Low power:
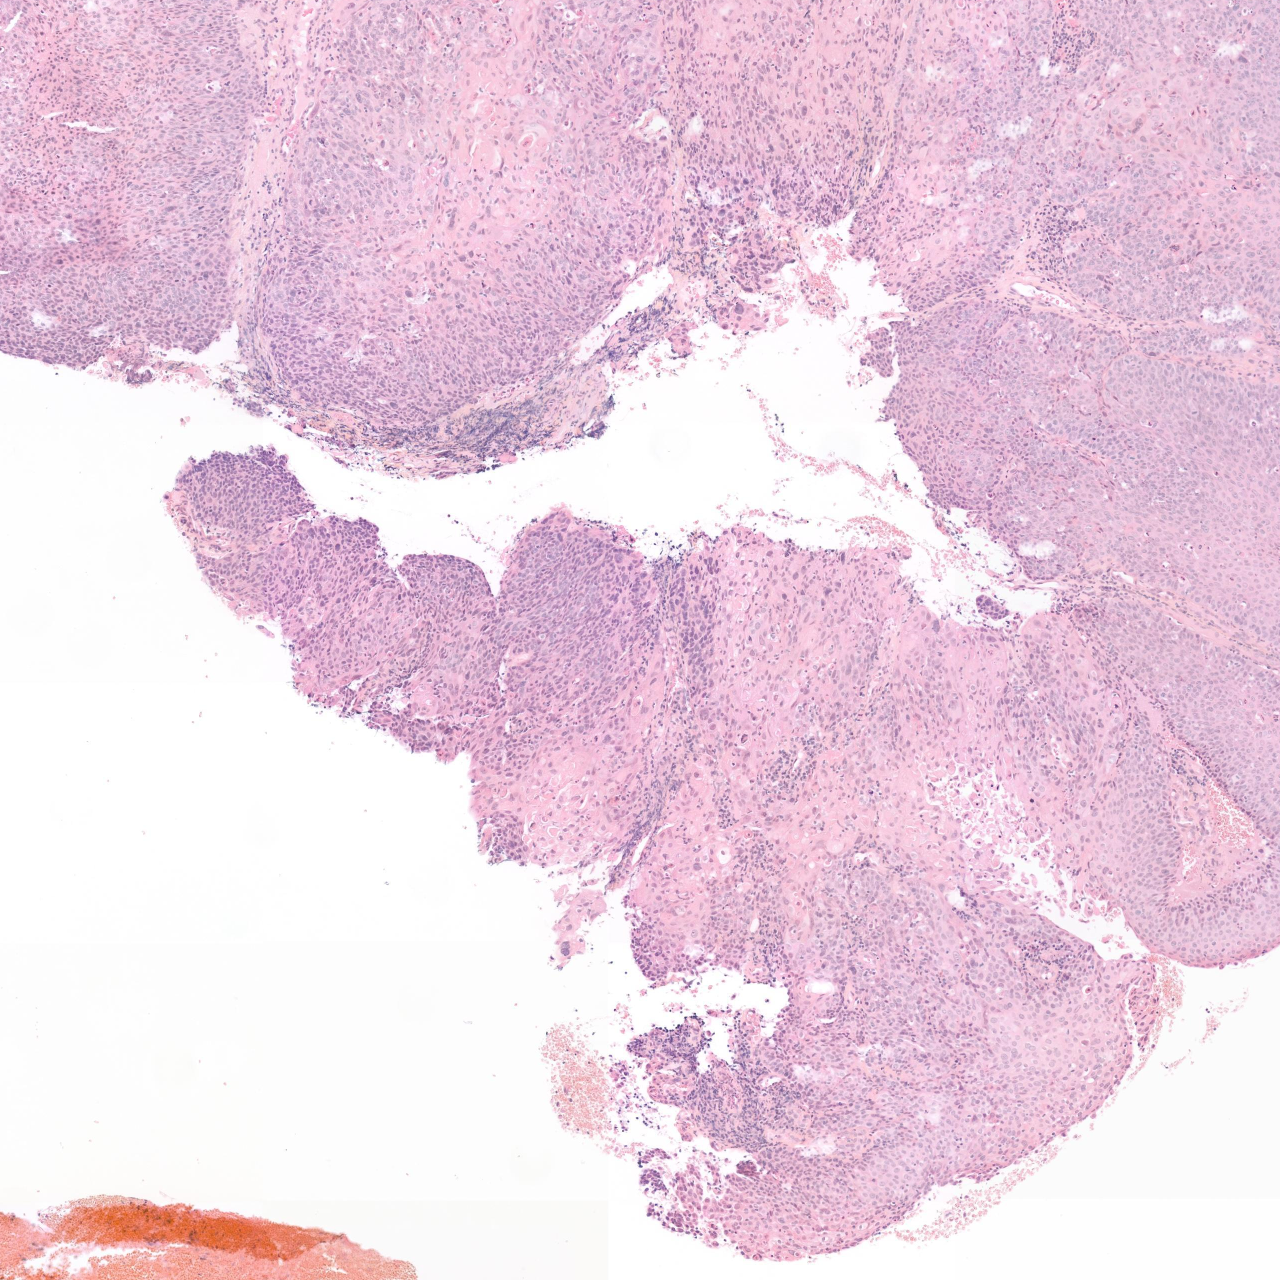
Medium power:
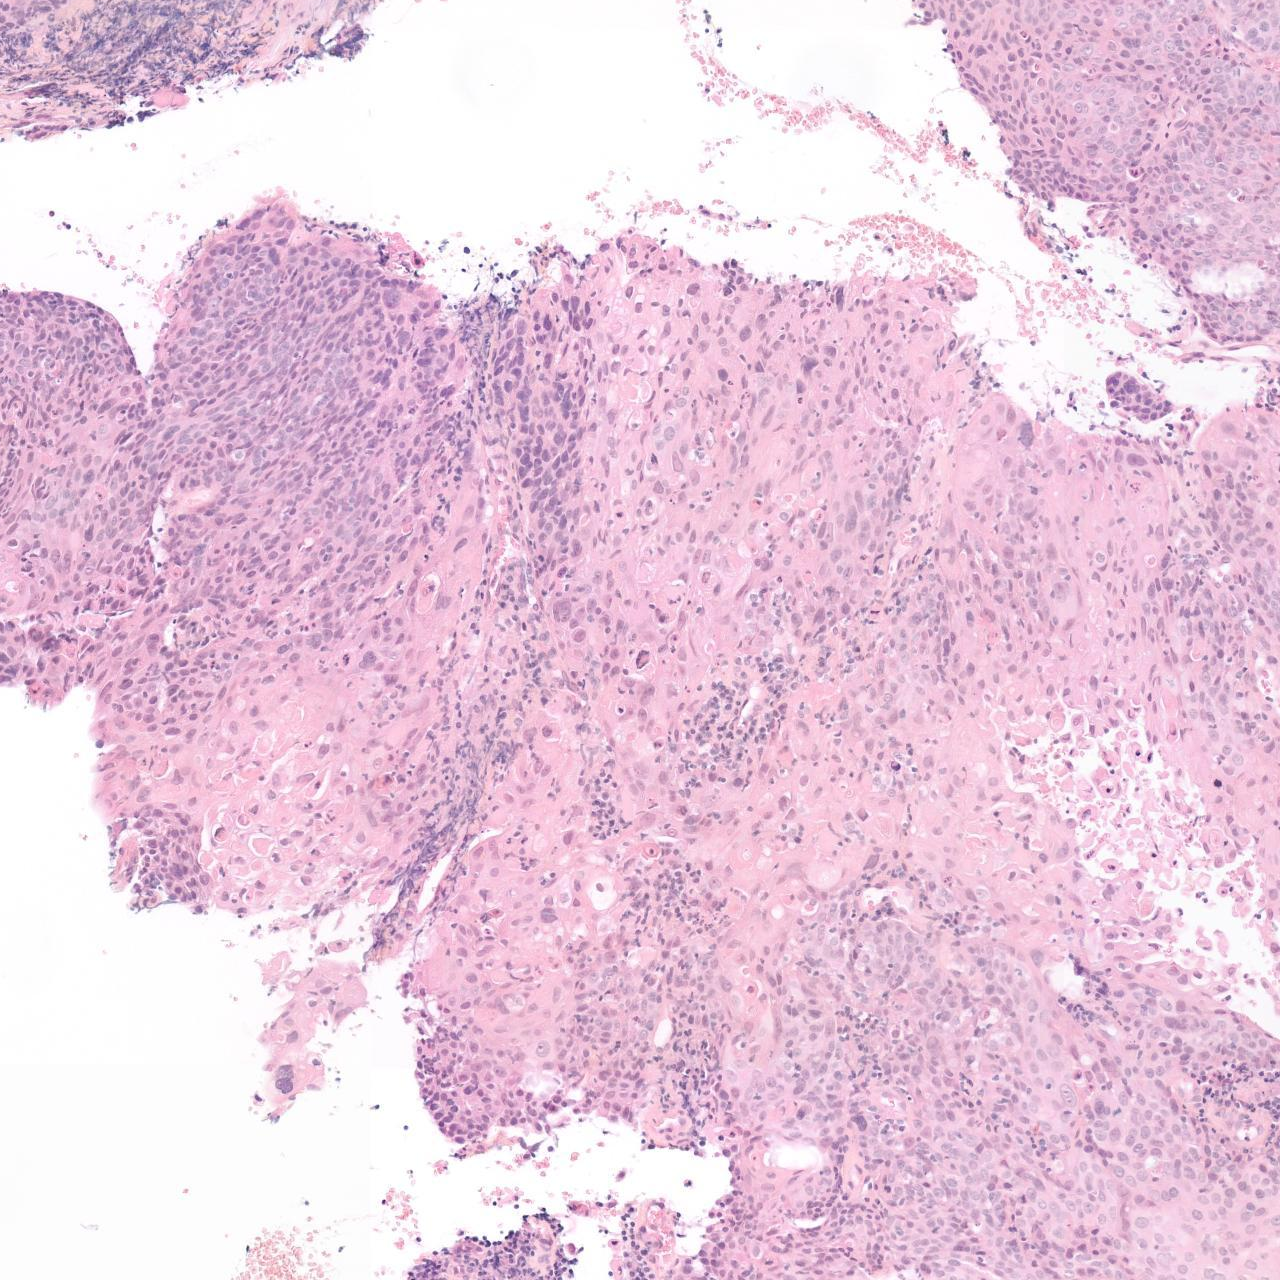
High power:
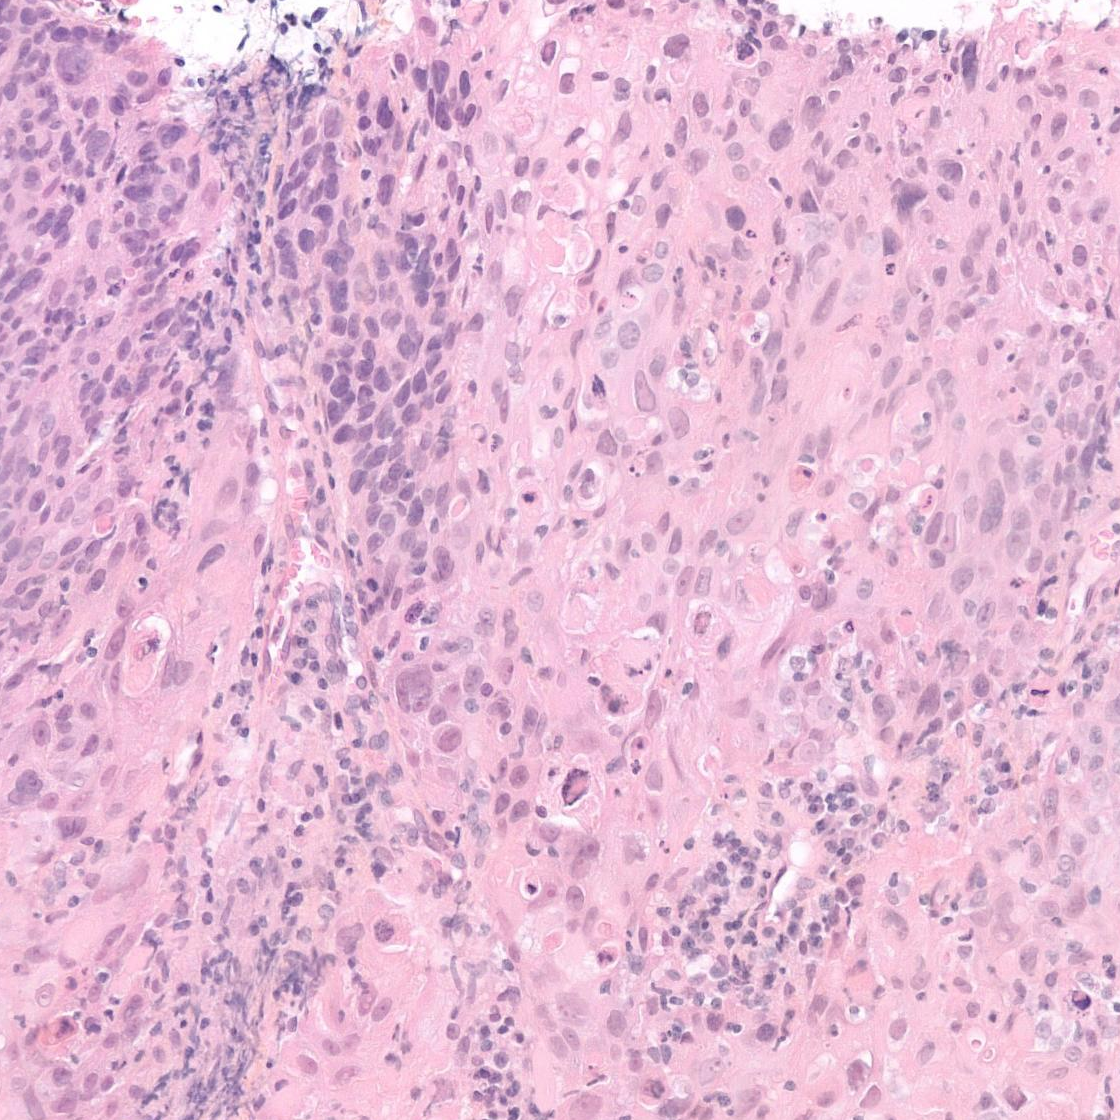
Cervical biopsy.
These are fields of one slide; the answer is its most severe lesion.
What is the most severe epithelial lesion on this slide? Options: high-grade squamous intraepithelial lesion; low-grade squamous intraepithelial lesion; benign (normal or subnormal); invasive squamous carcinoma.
Invasive squamous carcinoma.